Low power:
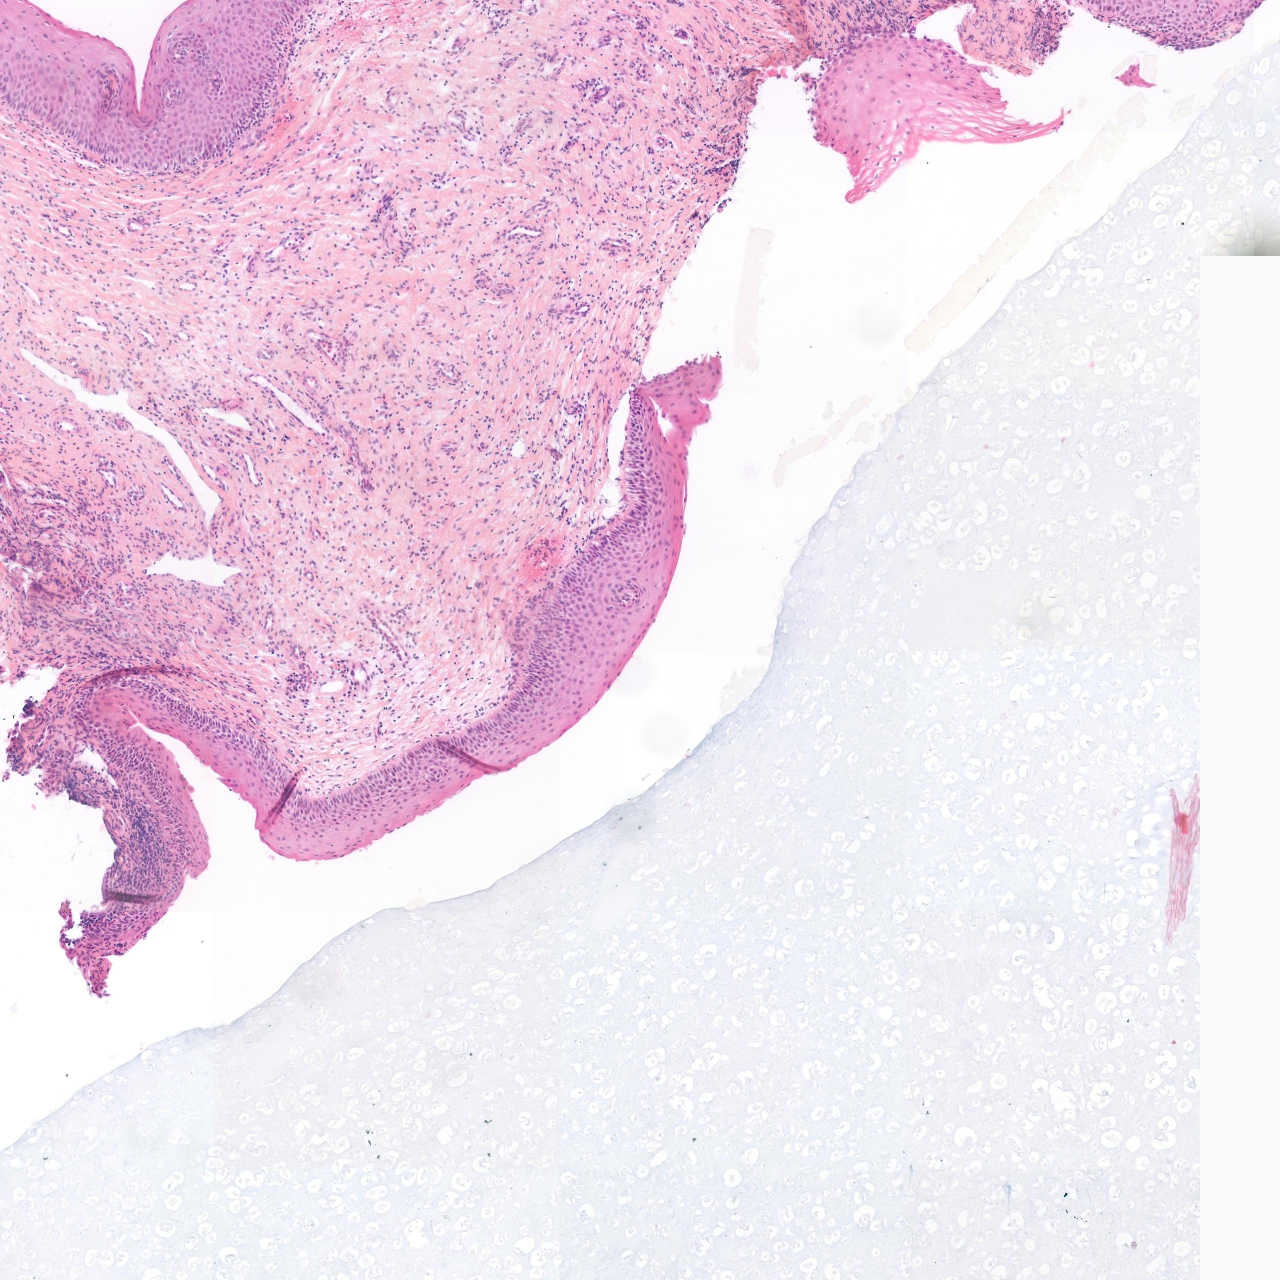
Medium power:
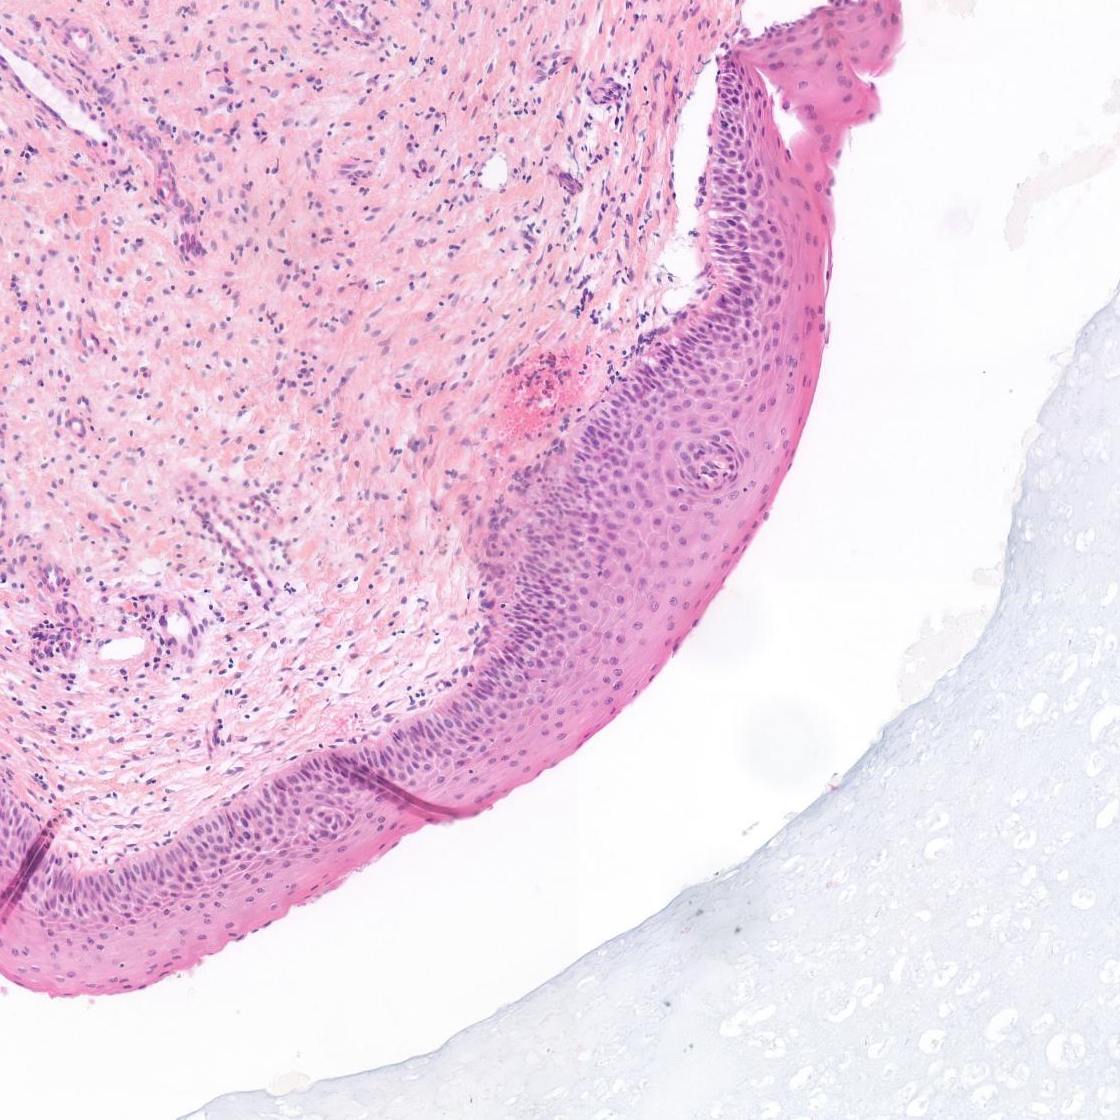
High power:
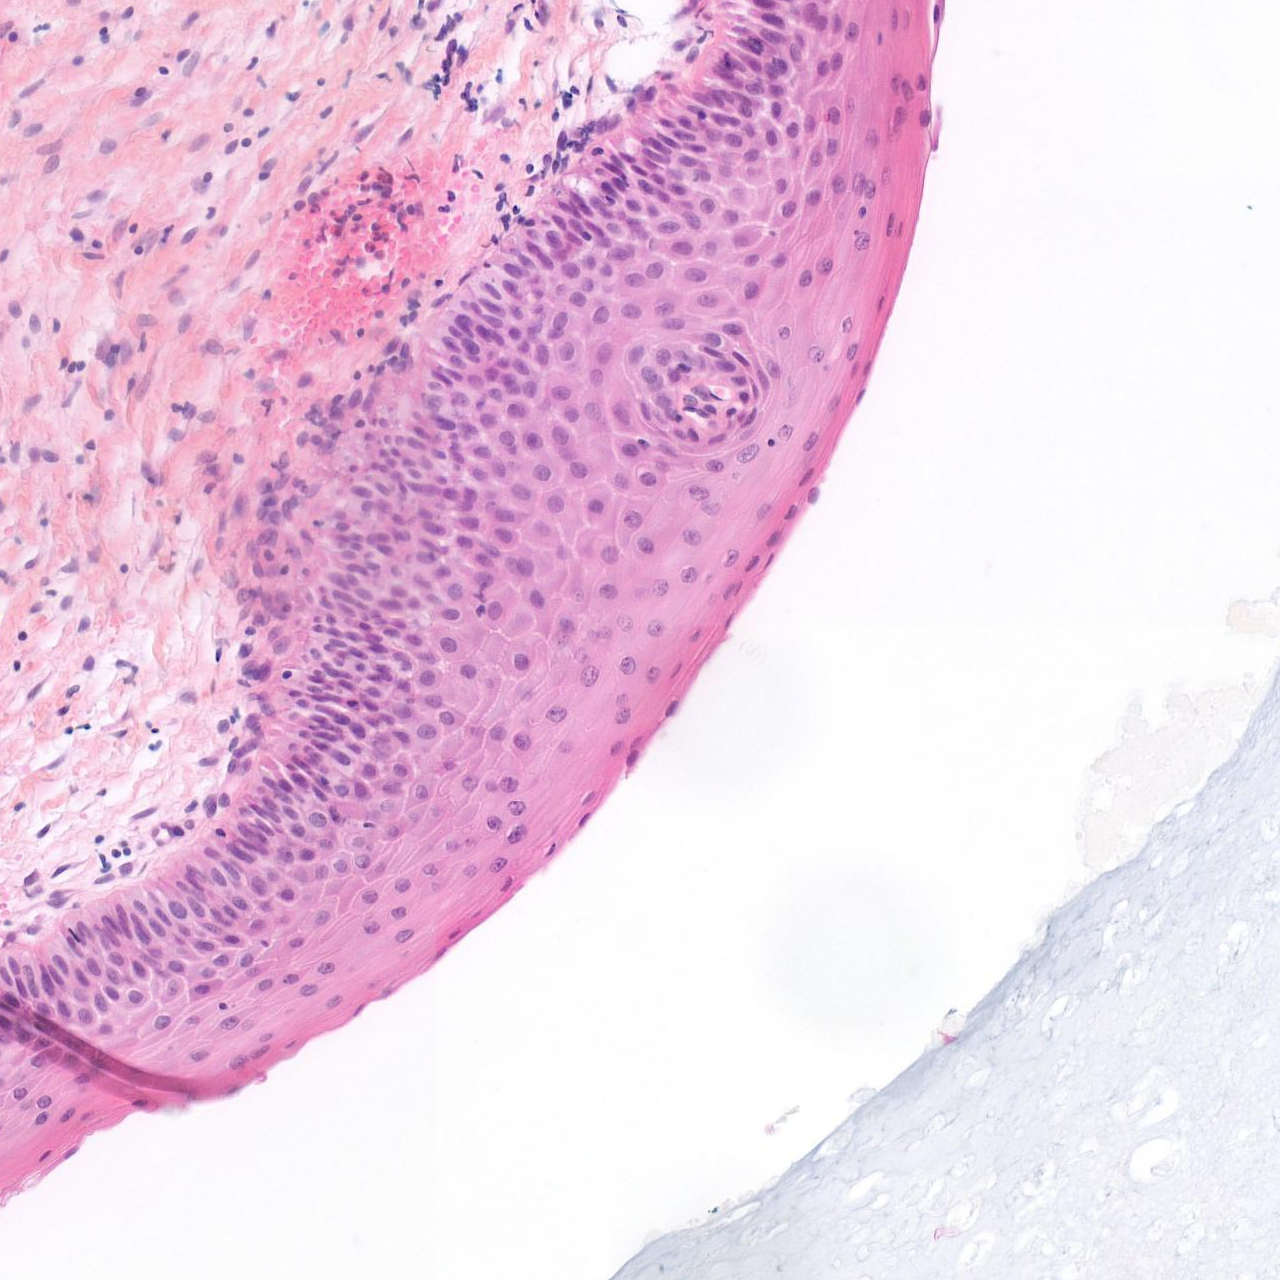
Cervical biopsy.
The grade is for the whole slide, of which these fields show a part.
Slide grade: benign (normal or subnormal).